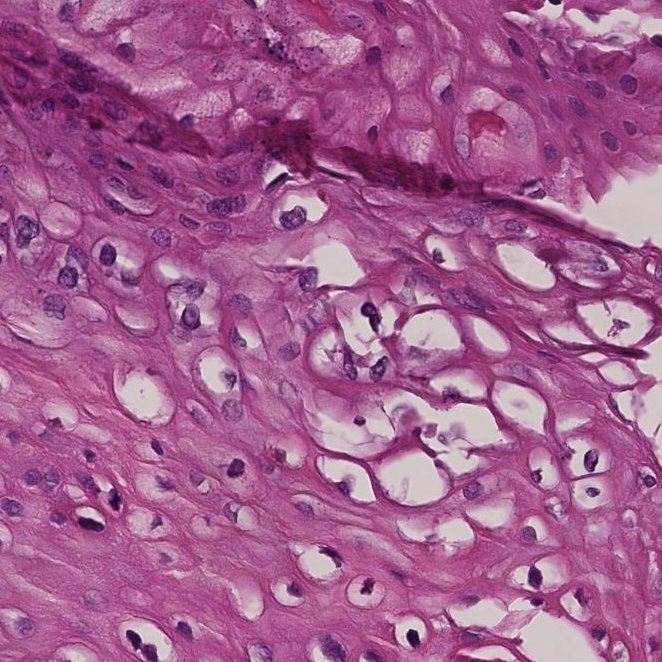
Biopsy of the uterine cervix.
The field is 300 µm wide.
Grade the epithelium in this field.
LSIL (low-grade squamous intraepithelial lesion).